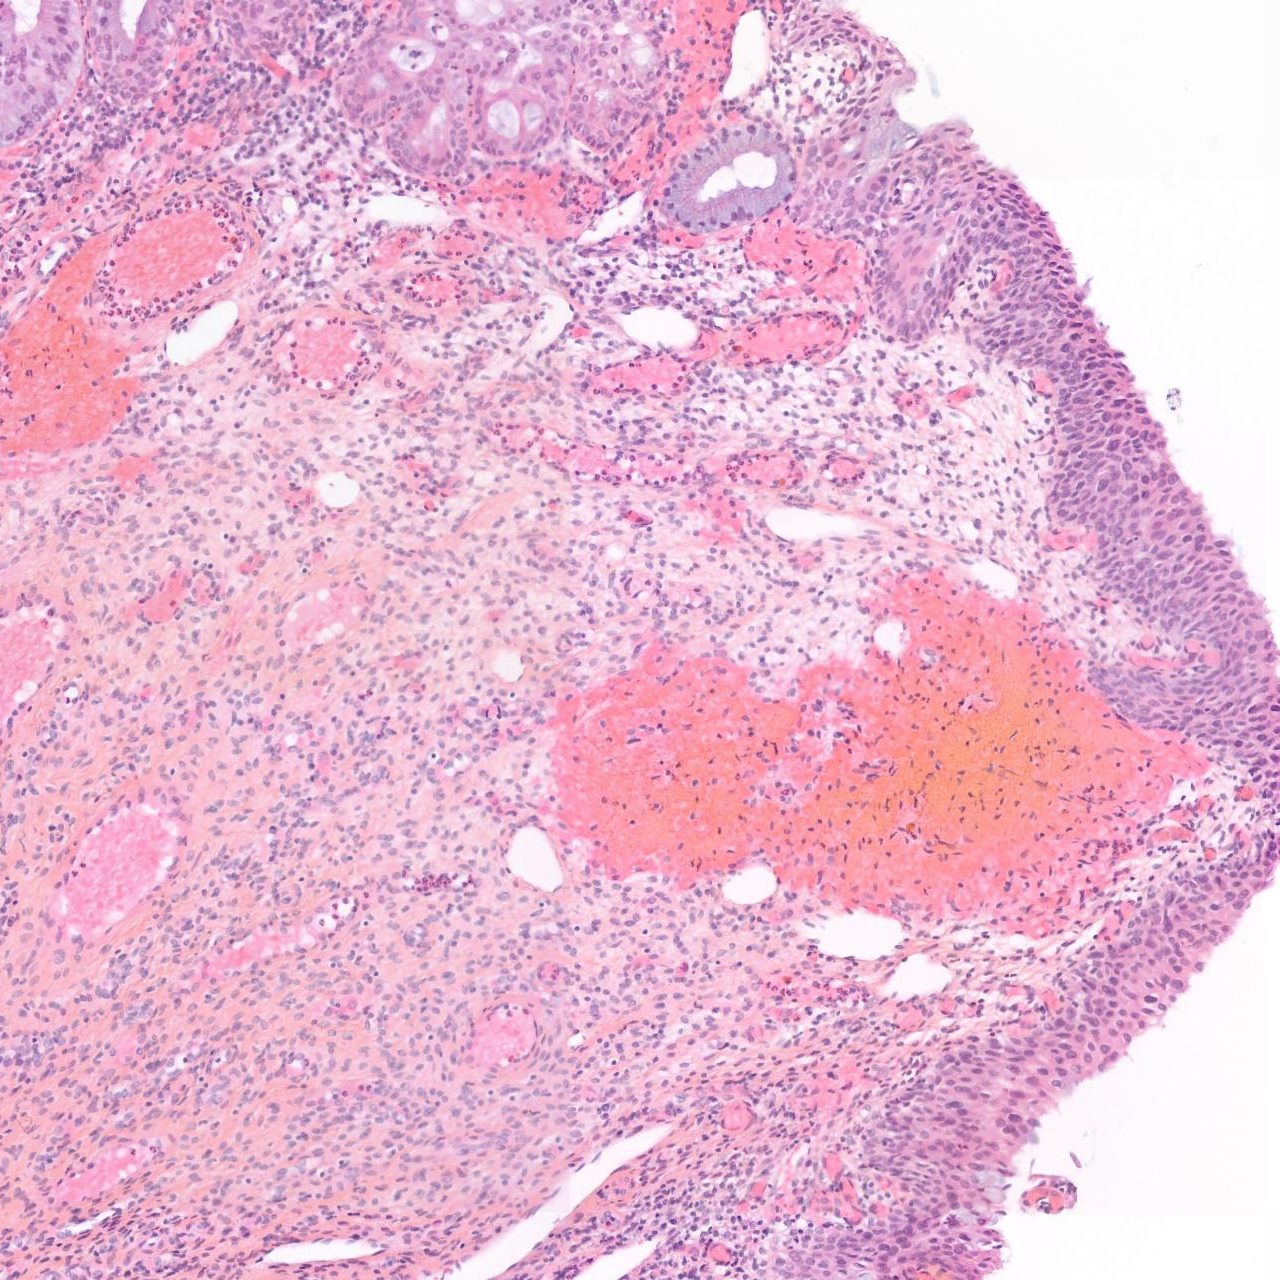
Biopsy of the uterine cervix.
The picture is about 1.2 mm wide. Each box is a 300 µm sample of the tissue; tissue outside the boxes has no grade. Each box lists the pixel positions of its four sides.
HSIL (high-grade squamous intraepithelial lesion): left=819, top=178, right=1128, bottom=487; left=939, top=527, right=1248, bottom=836; left=765, top=925, right=1075, bottom=1234